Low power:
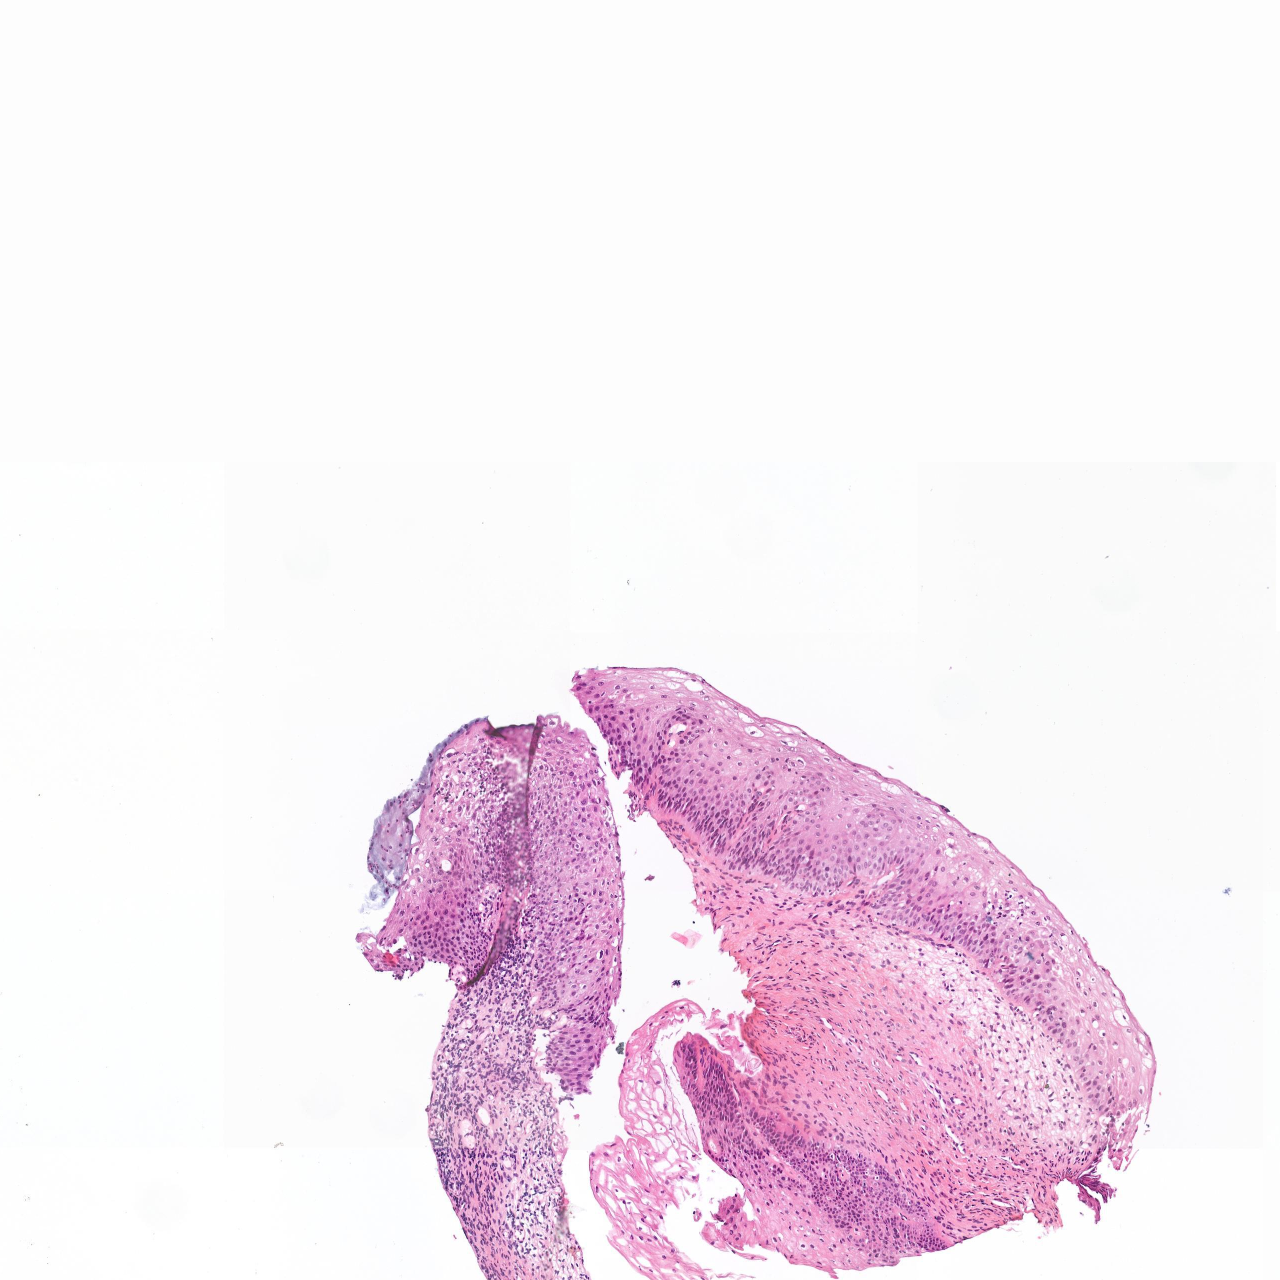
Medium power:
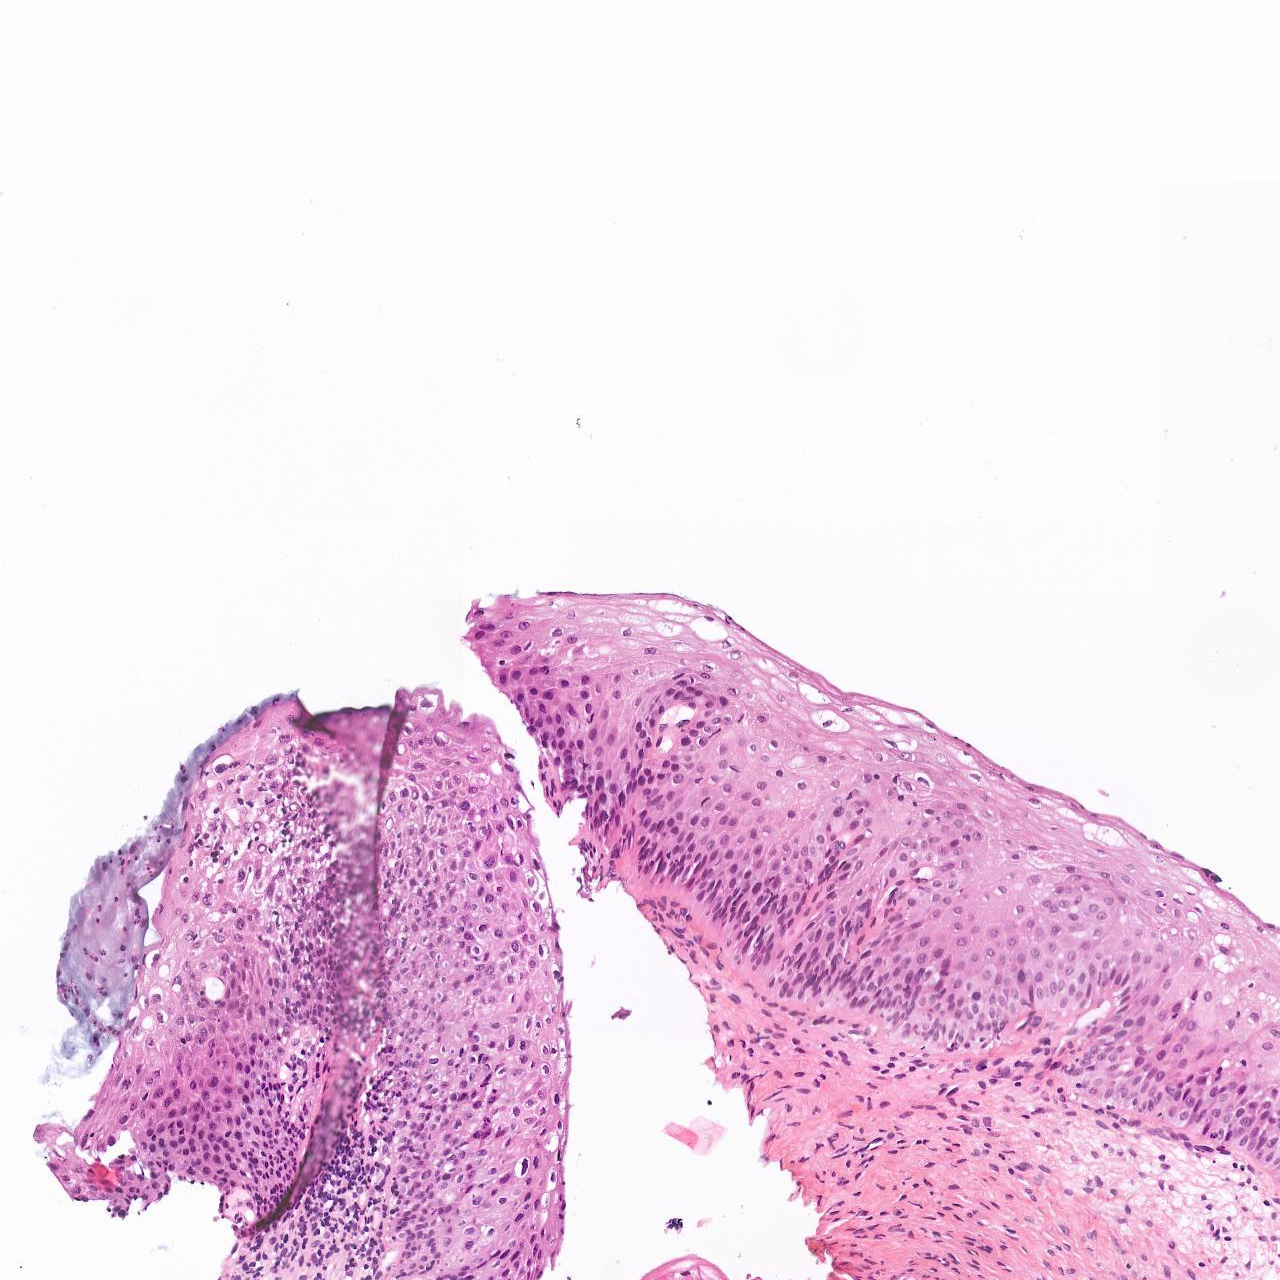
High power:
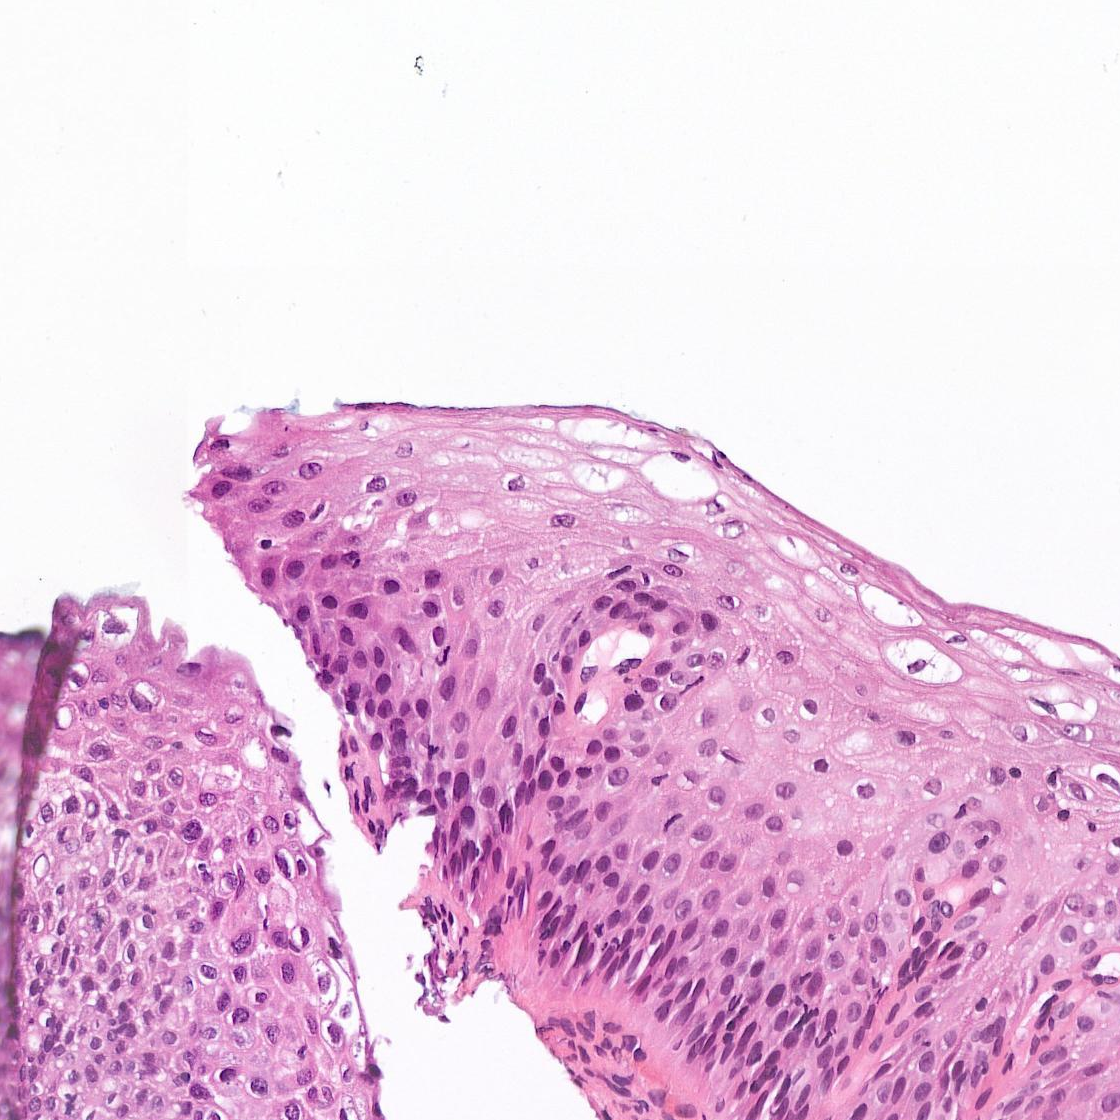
Cervical biopsy.
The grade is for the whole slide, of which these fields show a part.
Most severe finding on the slide: low-grade squamous intraepithelial lesion.